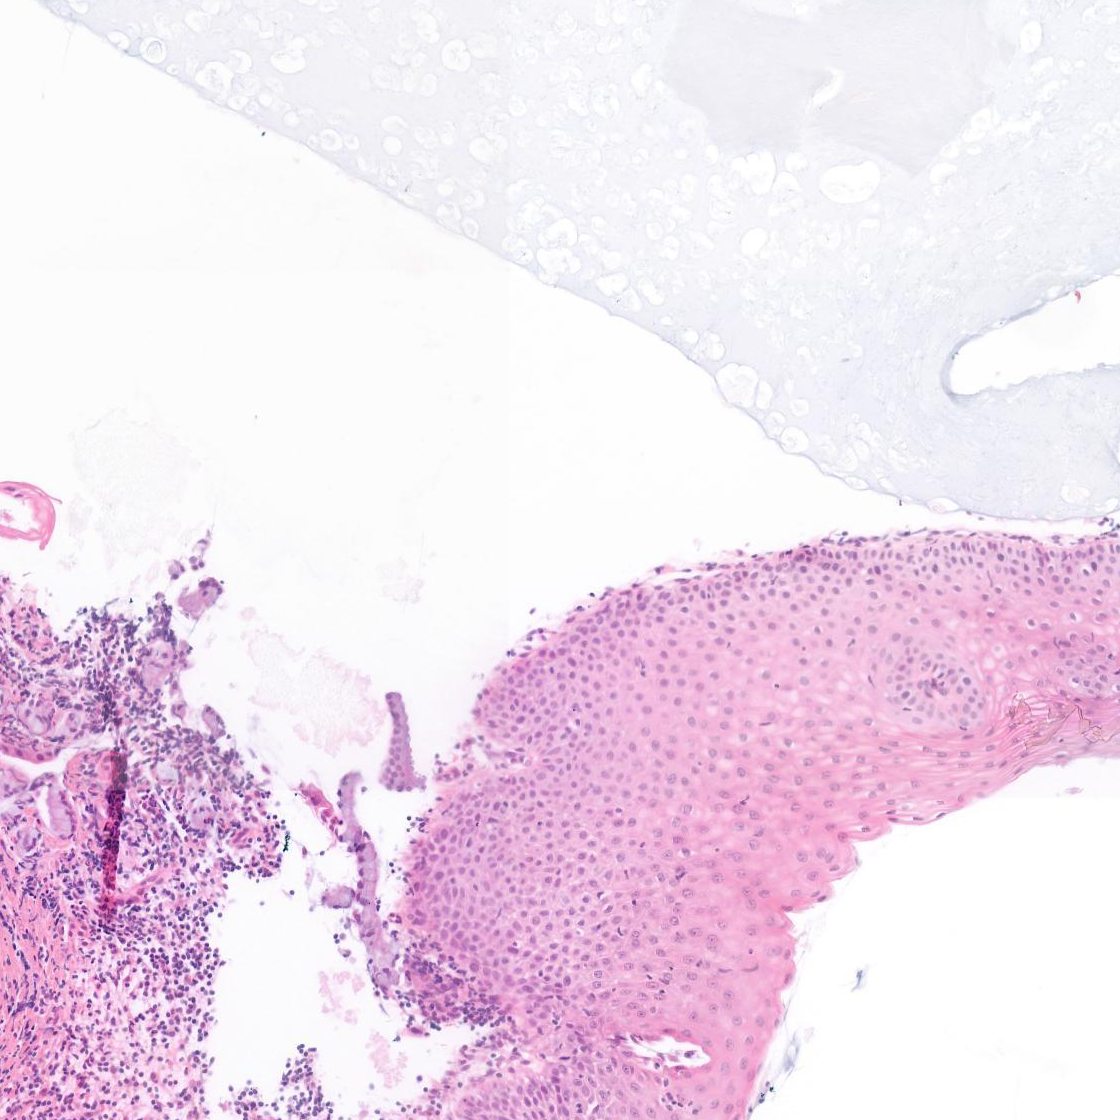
Biopsy of the uterine cervix.
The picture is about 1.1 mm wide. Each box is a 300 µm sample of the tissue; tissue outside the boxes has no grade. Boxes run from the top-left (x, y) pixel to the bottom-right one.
Benign (normal or subnormal): (589, 515) to (899, 824)